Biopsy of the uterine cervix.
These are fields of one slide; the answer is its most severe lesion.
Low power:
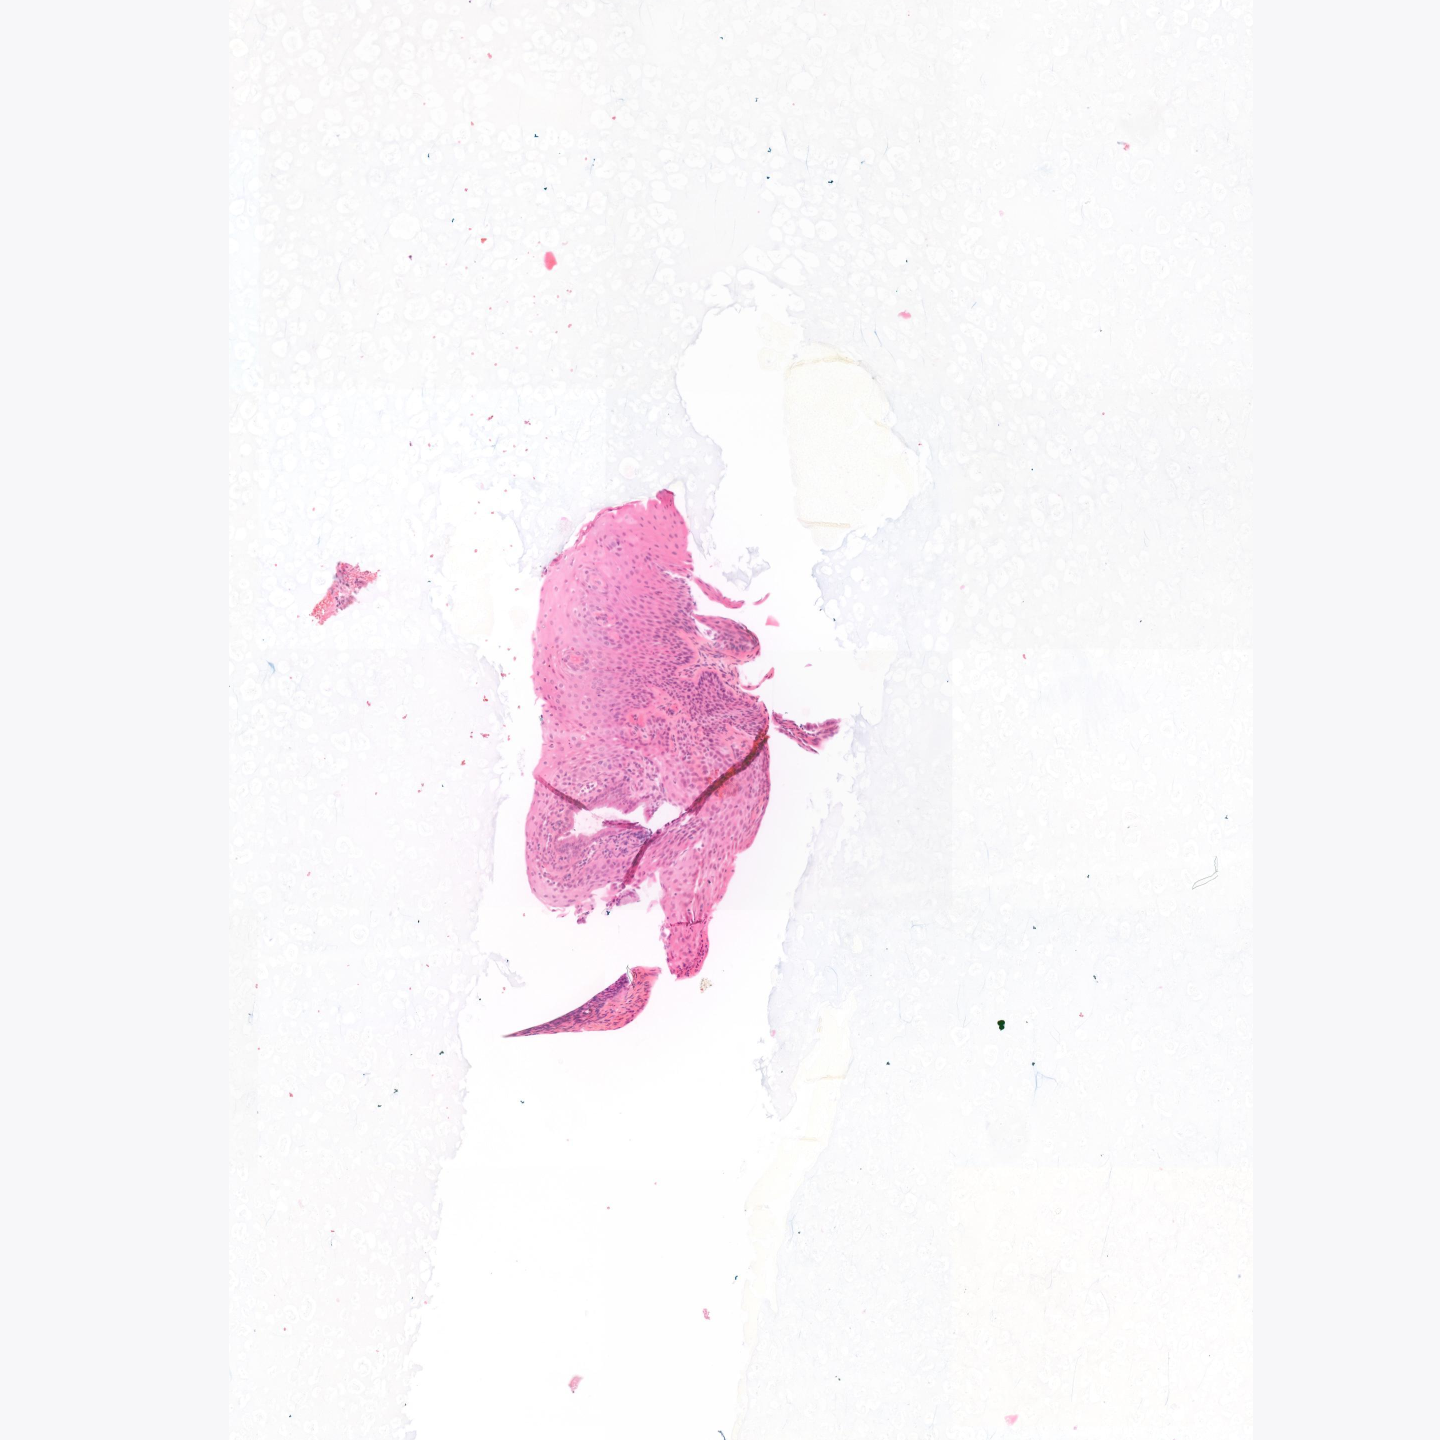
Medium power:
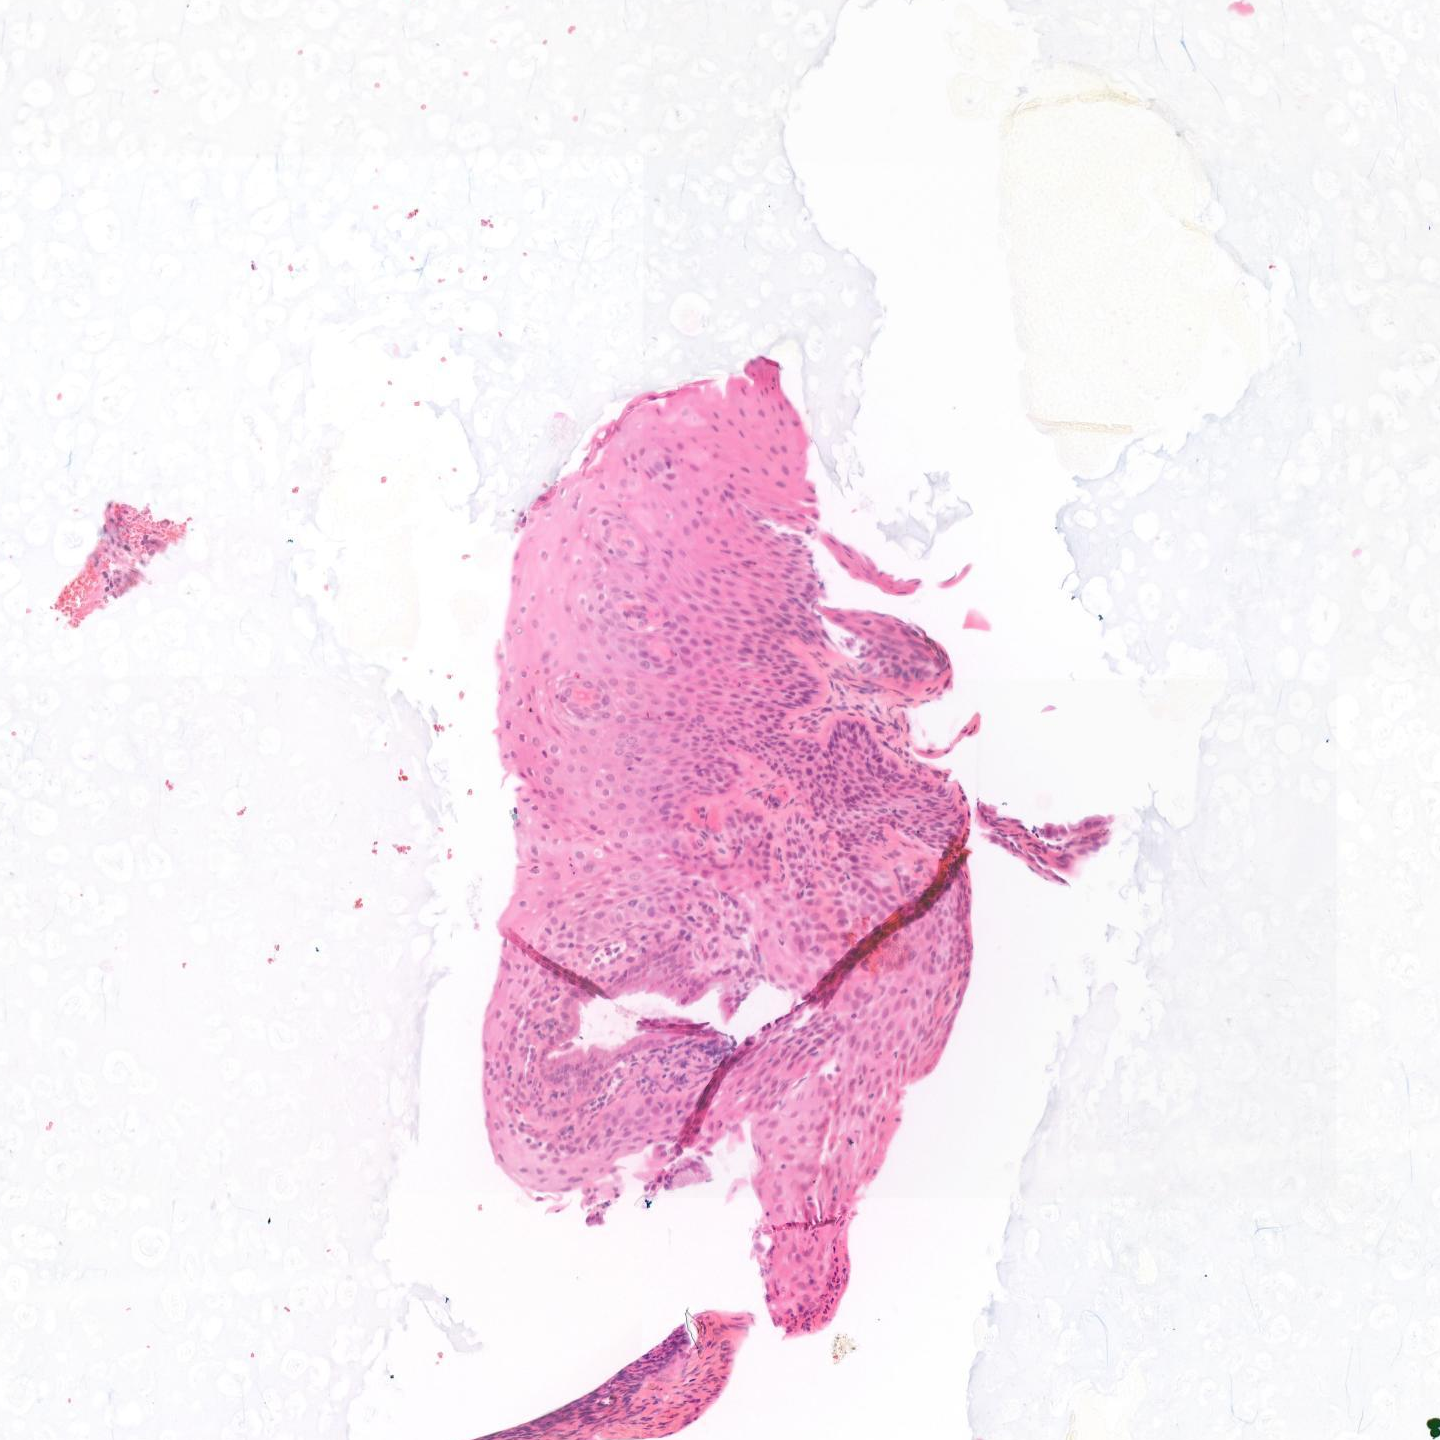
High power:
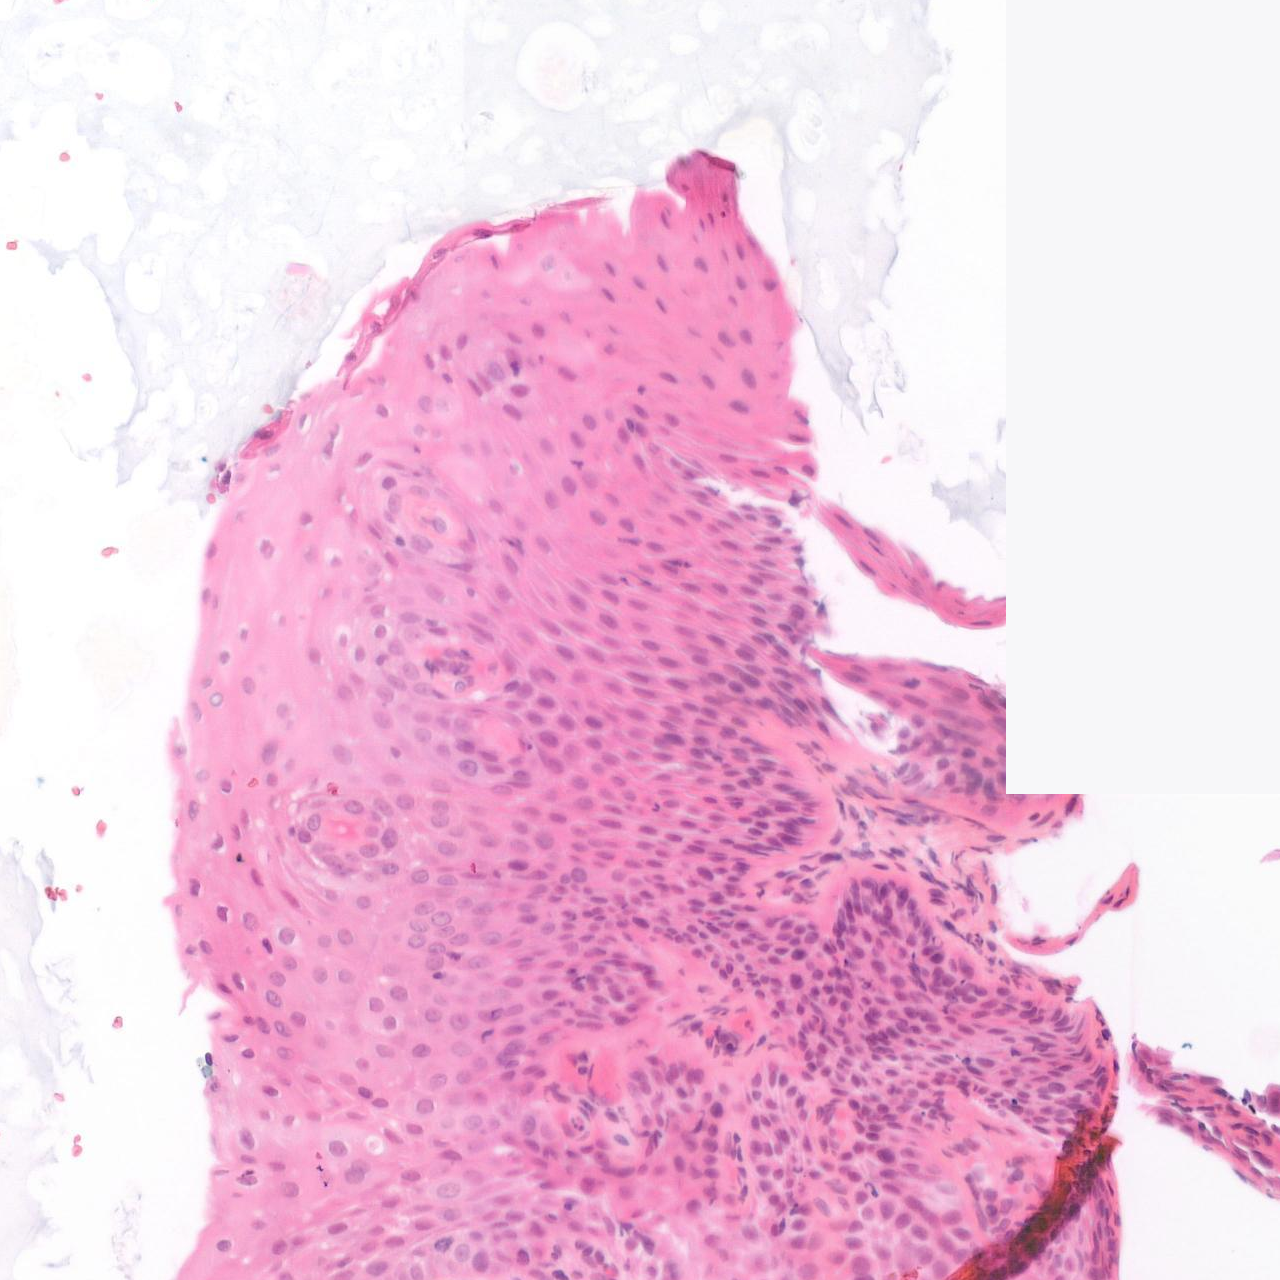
Slide grade: benign (normal or subnormal).